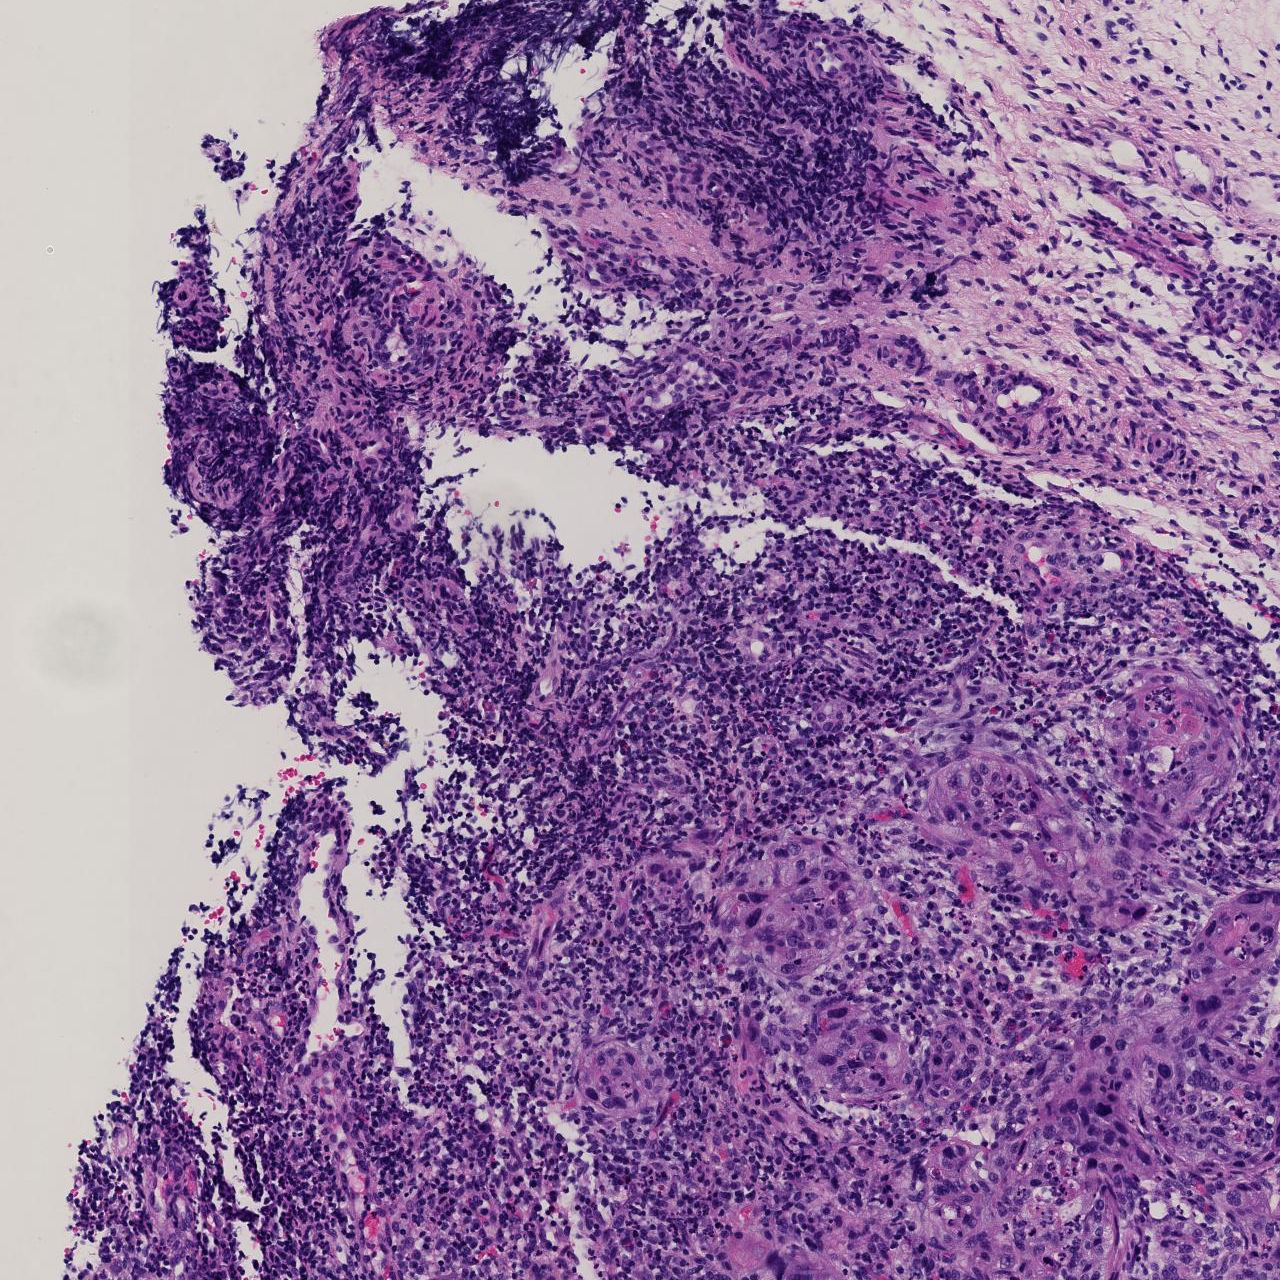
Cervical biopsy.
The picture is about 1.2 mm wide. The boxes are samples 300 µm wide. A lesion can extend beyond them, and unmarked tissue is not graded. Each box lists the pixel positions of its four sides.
Invasive cancer (squamous carcinoma): left=698, top=640, right=1030, bottom=972